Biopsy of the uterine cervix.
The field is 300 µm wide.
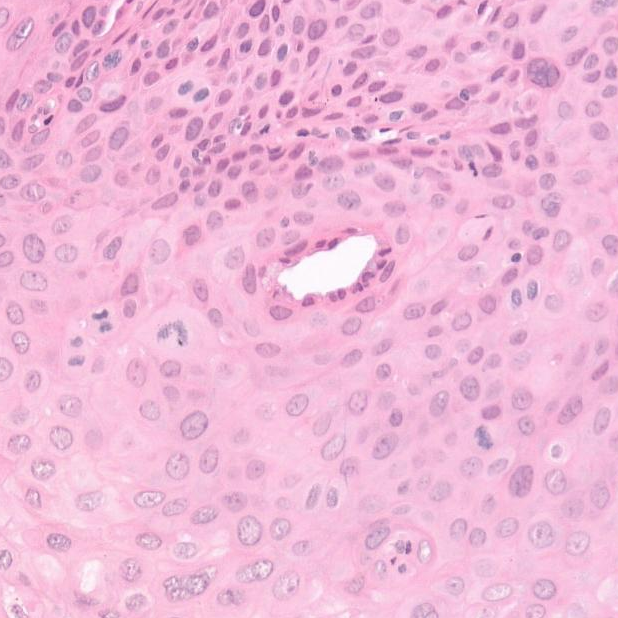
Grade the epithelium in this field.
HSIL (high-grade squamous intraepithelial lesion).